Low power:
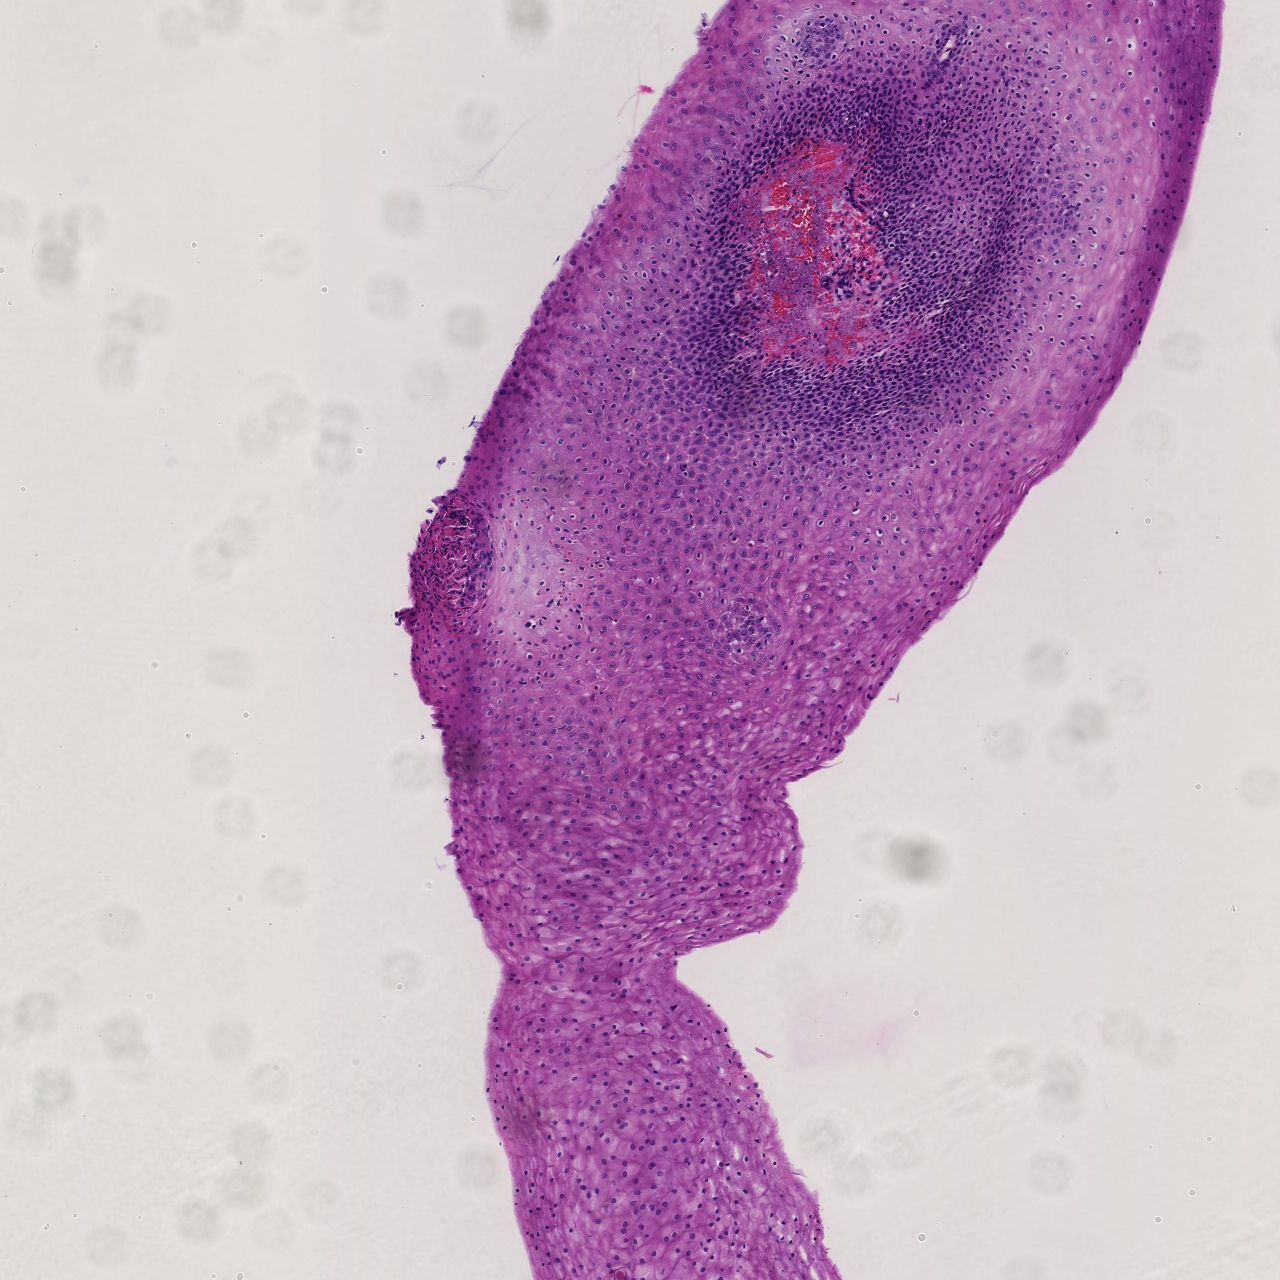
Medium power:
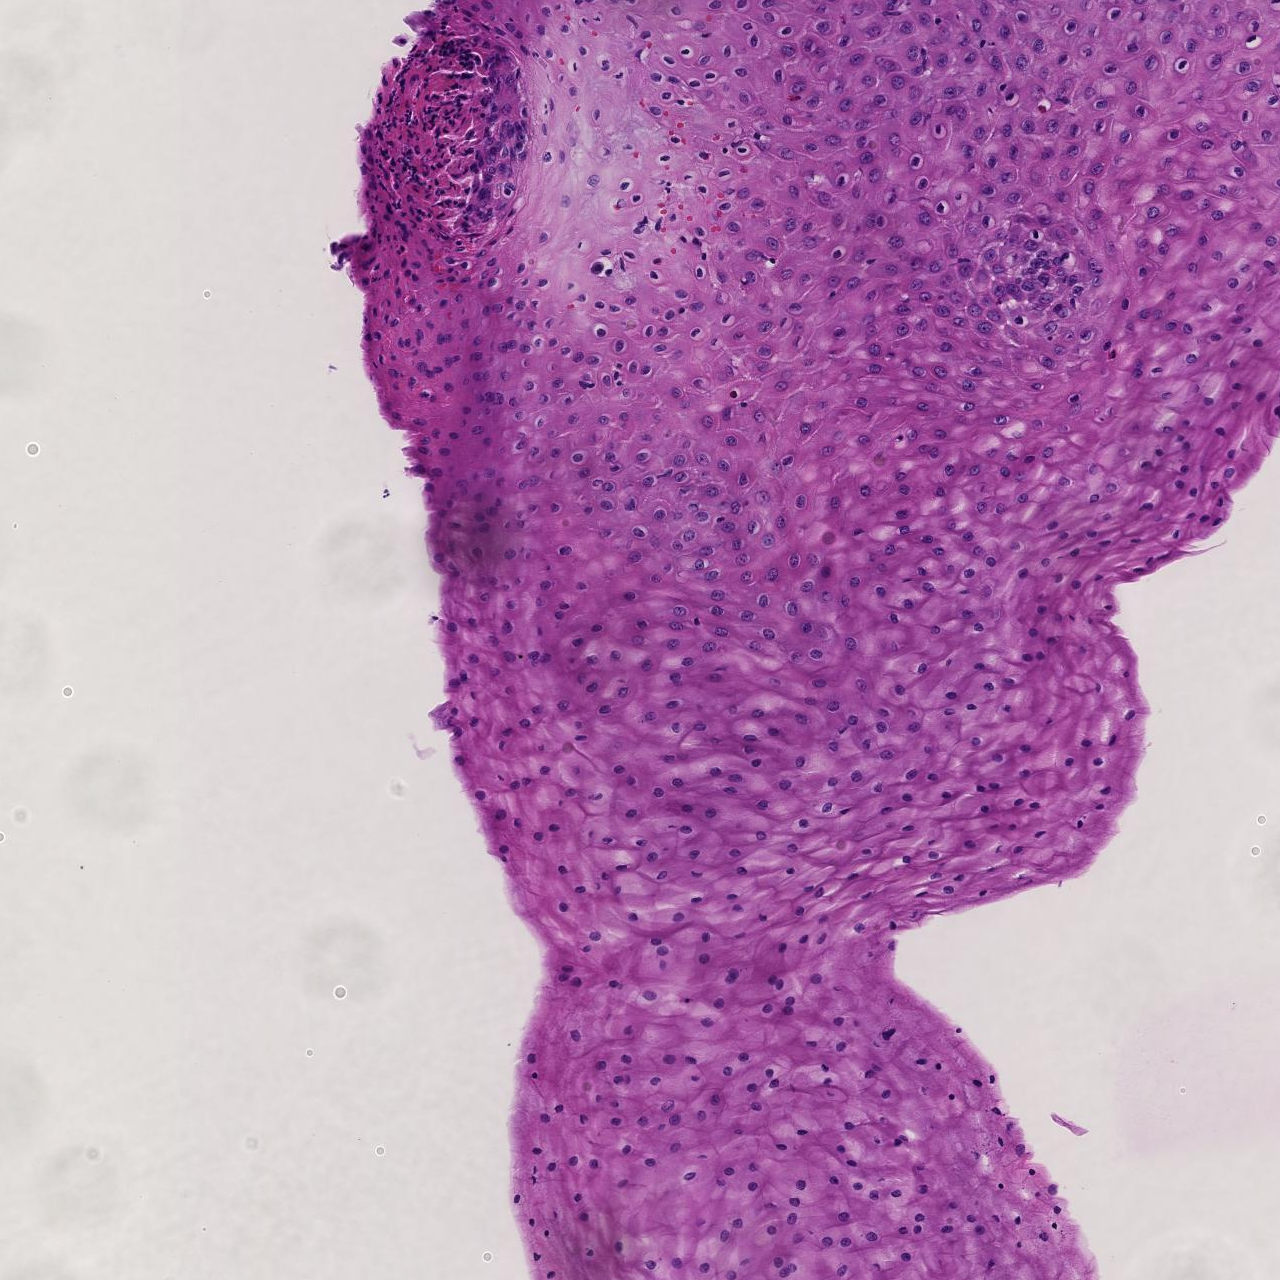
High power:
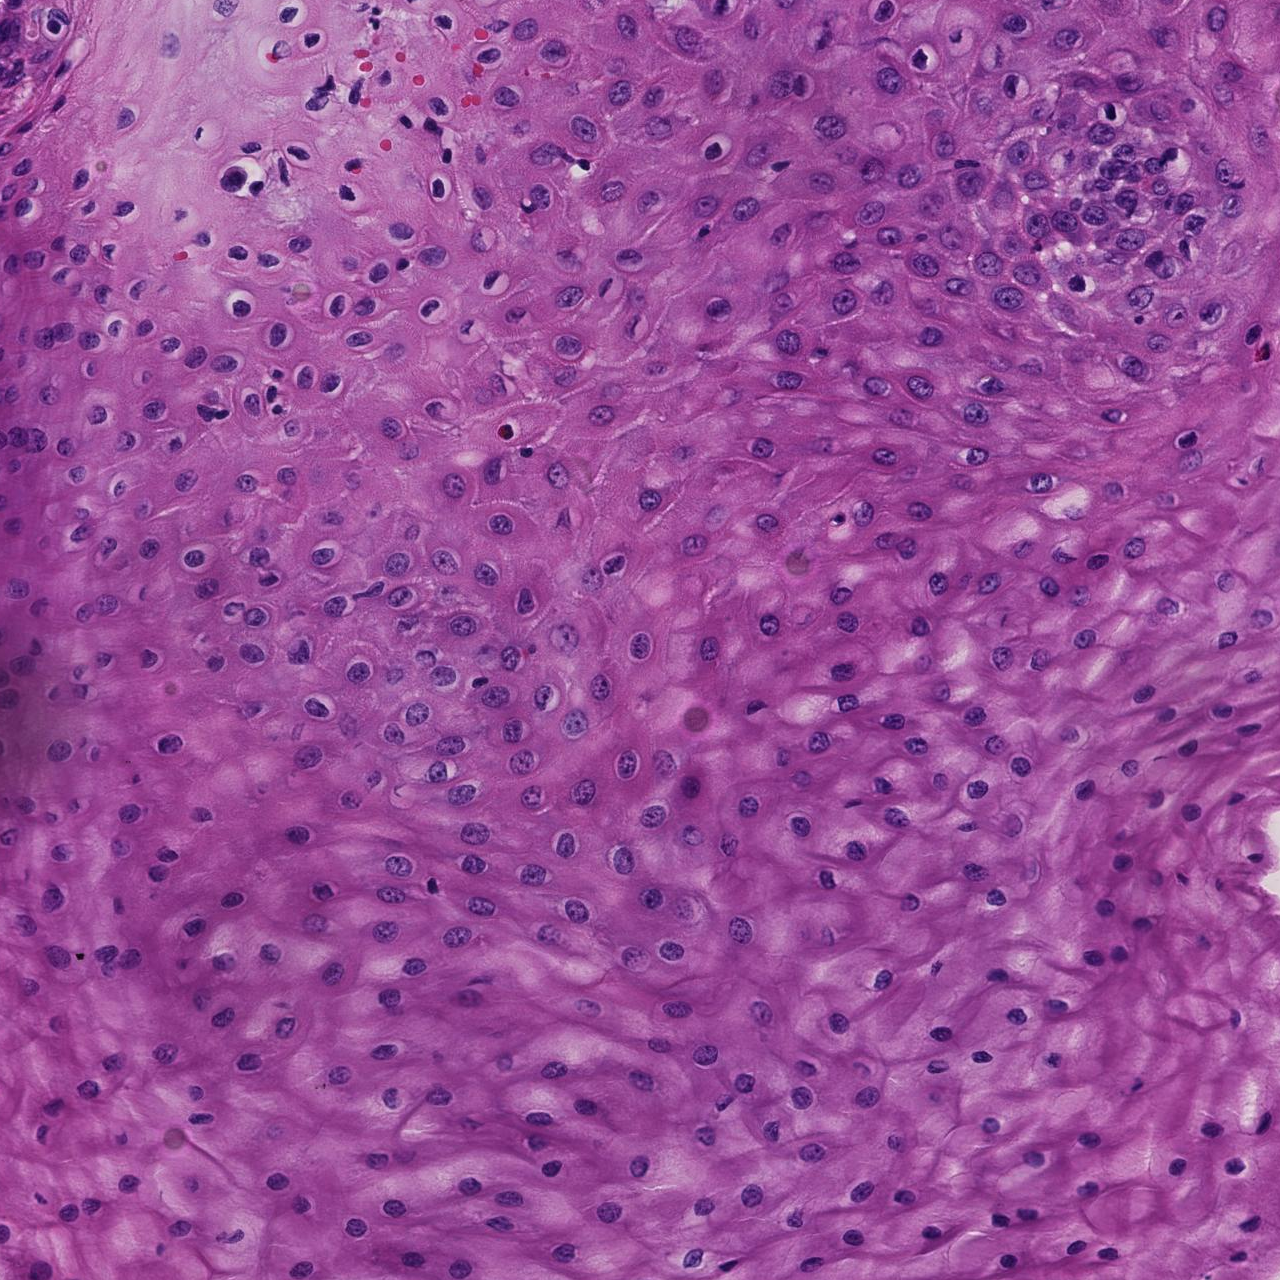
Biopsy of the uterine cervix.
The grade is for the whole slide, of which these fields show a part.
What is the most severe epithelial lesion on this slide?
Benign (normal or subnormal).